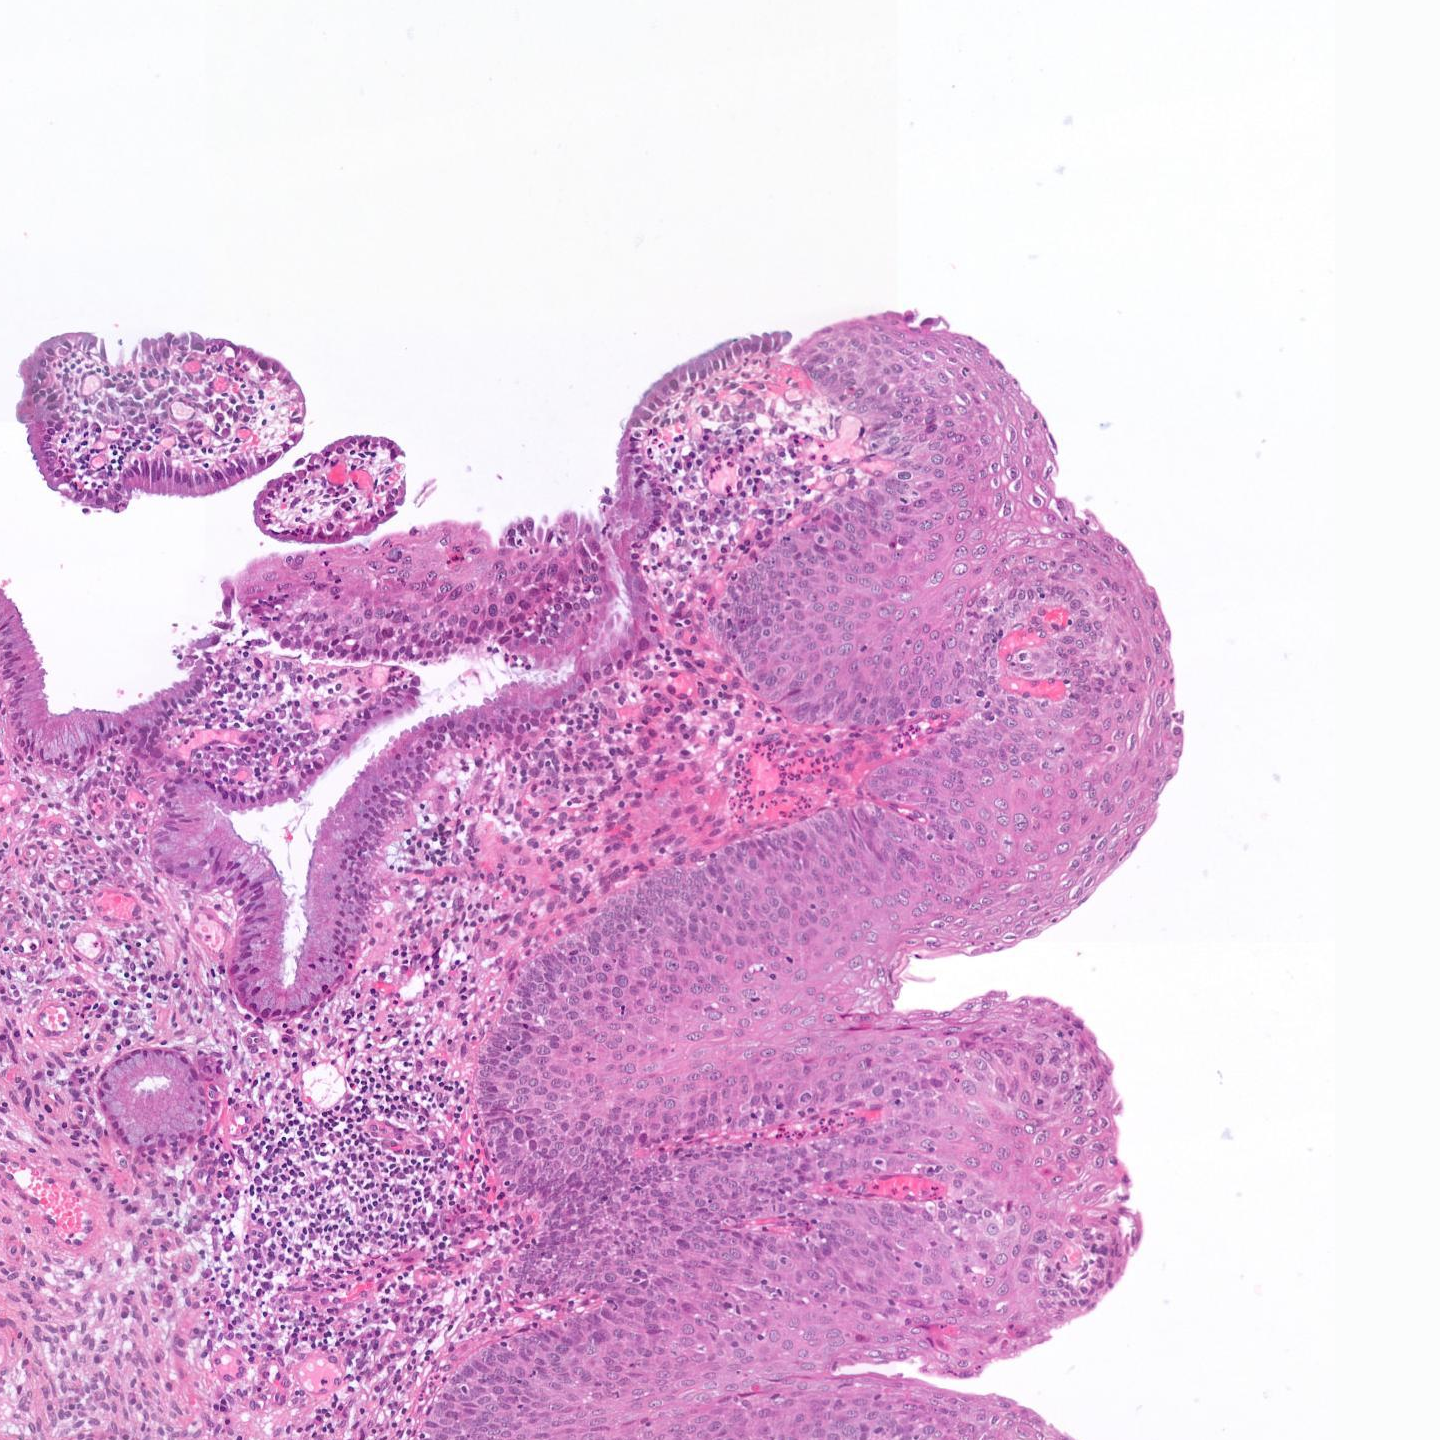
Cervical biopsy.
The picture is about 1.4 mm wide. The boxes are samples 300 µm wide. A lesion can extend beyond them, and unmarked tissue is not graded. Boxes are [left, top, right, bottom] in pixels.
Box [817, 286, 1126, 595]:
High-grade squamous intraepithelial lesion.
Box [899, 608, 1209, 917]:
High-grade squamous intraepithelial lesion.